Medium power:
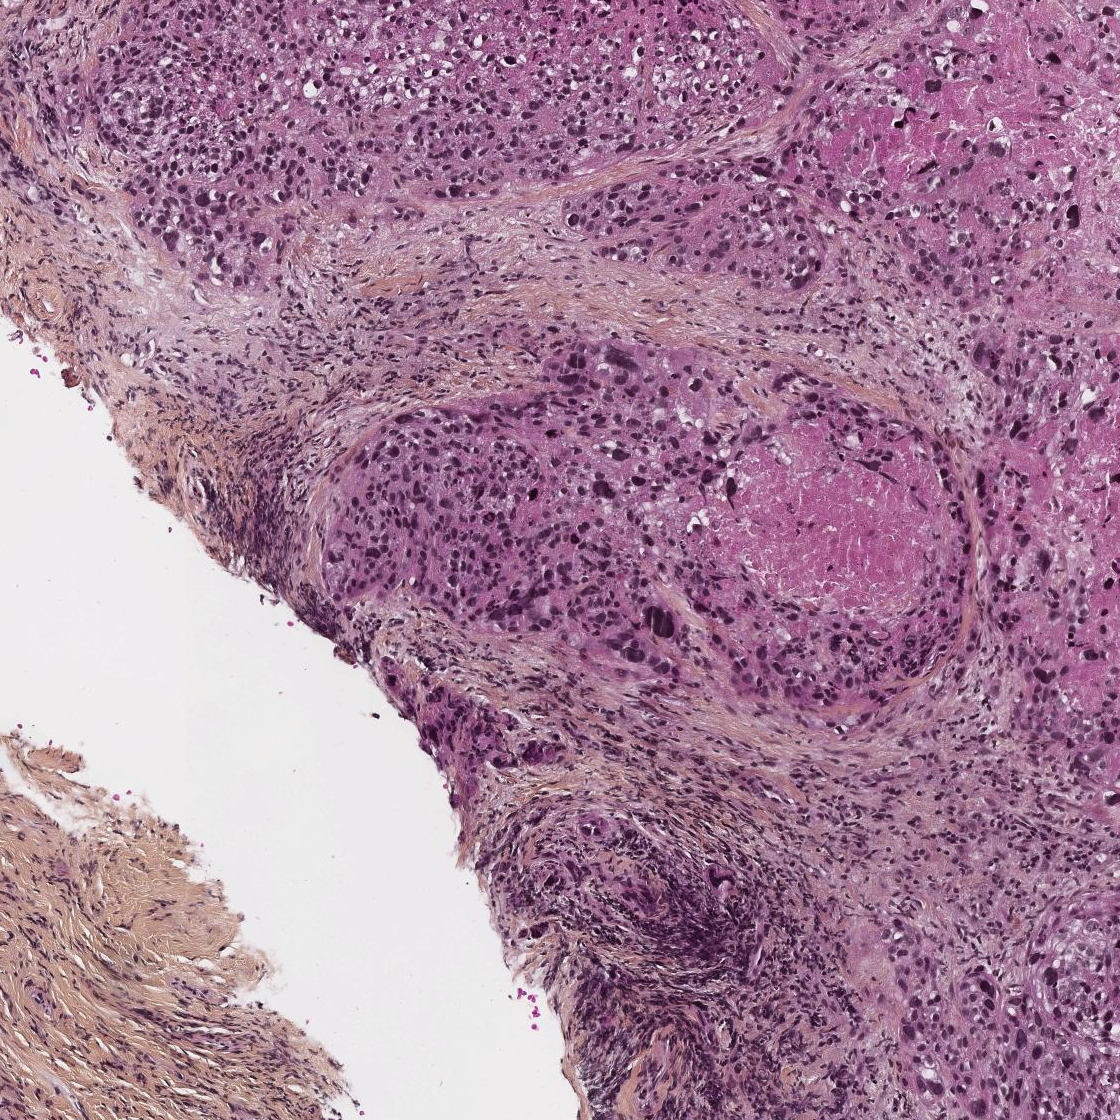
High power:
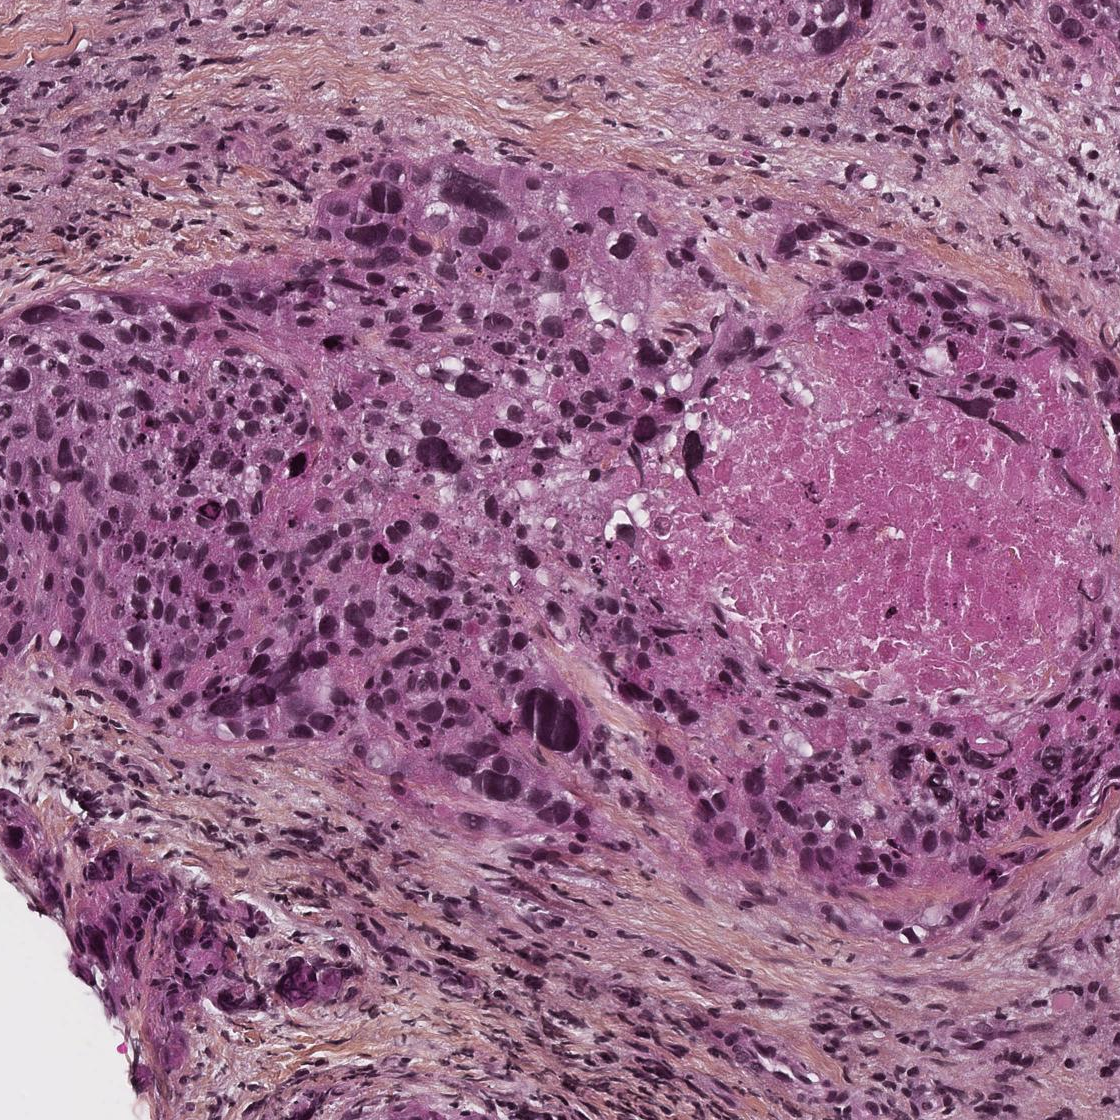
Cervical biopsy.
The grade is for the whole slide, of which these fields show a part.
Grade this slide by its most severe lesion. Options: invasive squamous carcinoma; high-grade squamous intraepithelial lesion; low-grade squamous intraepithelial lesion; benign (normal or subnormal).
Invasive squamous carcinoma.